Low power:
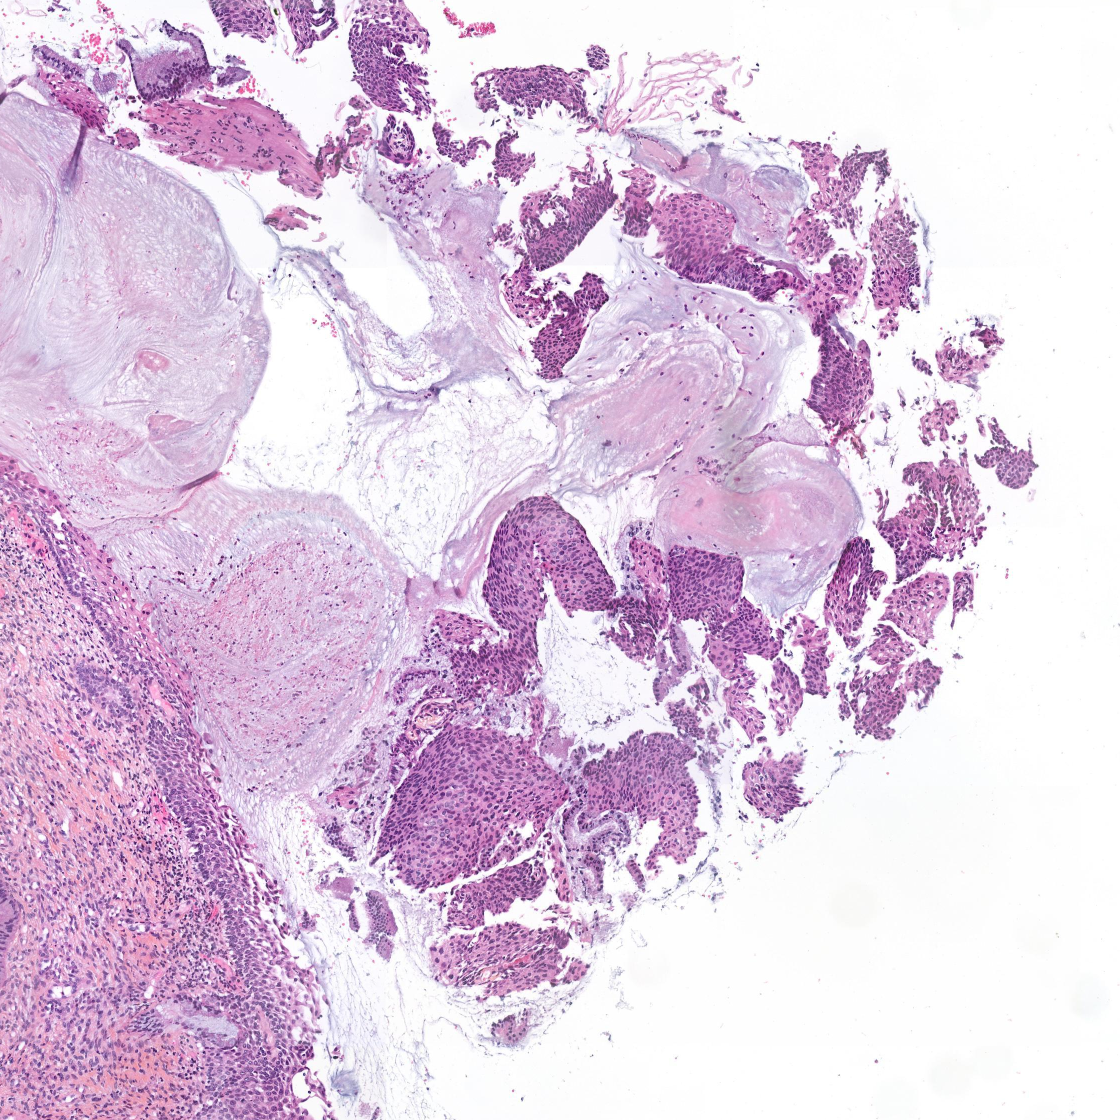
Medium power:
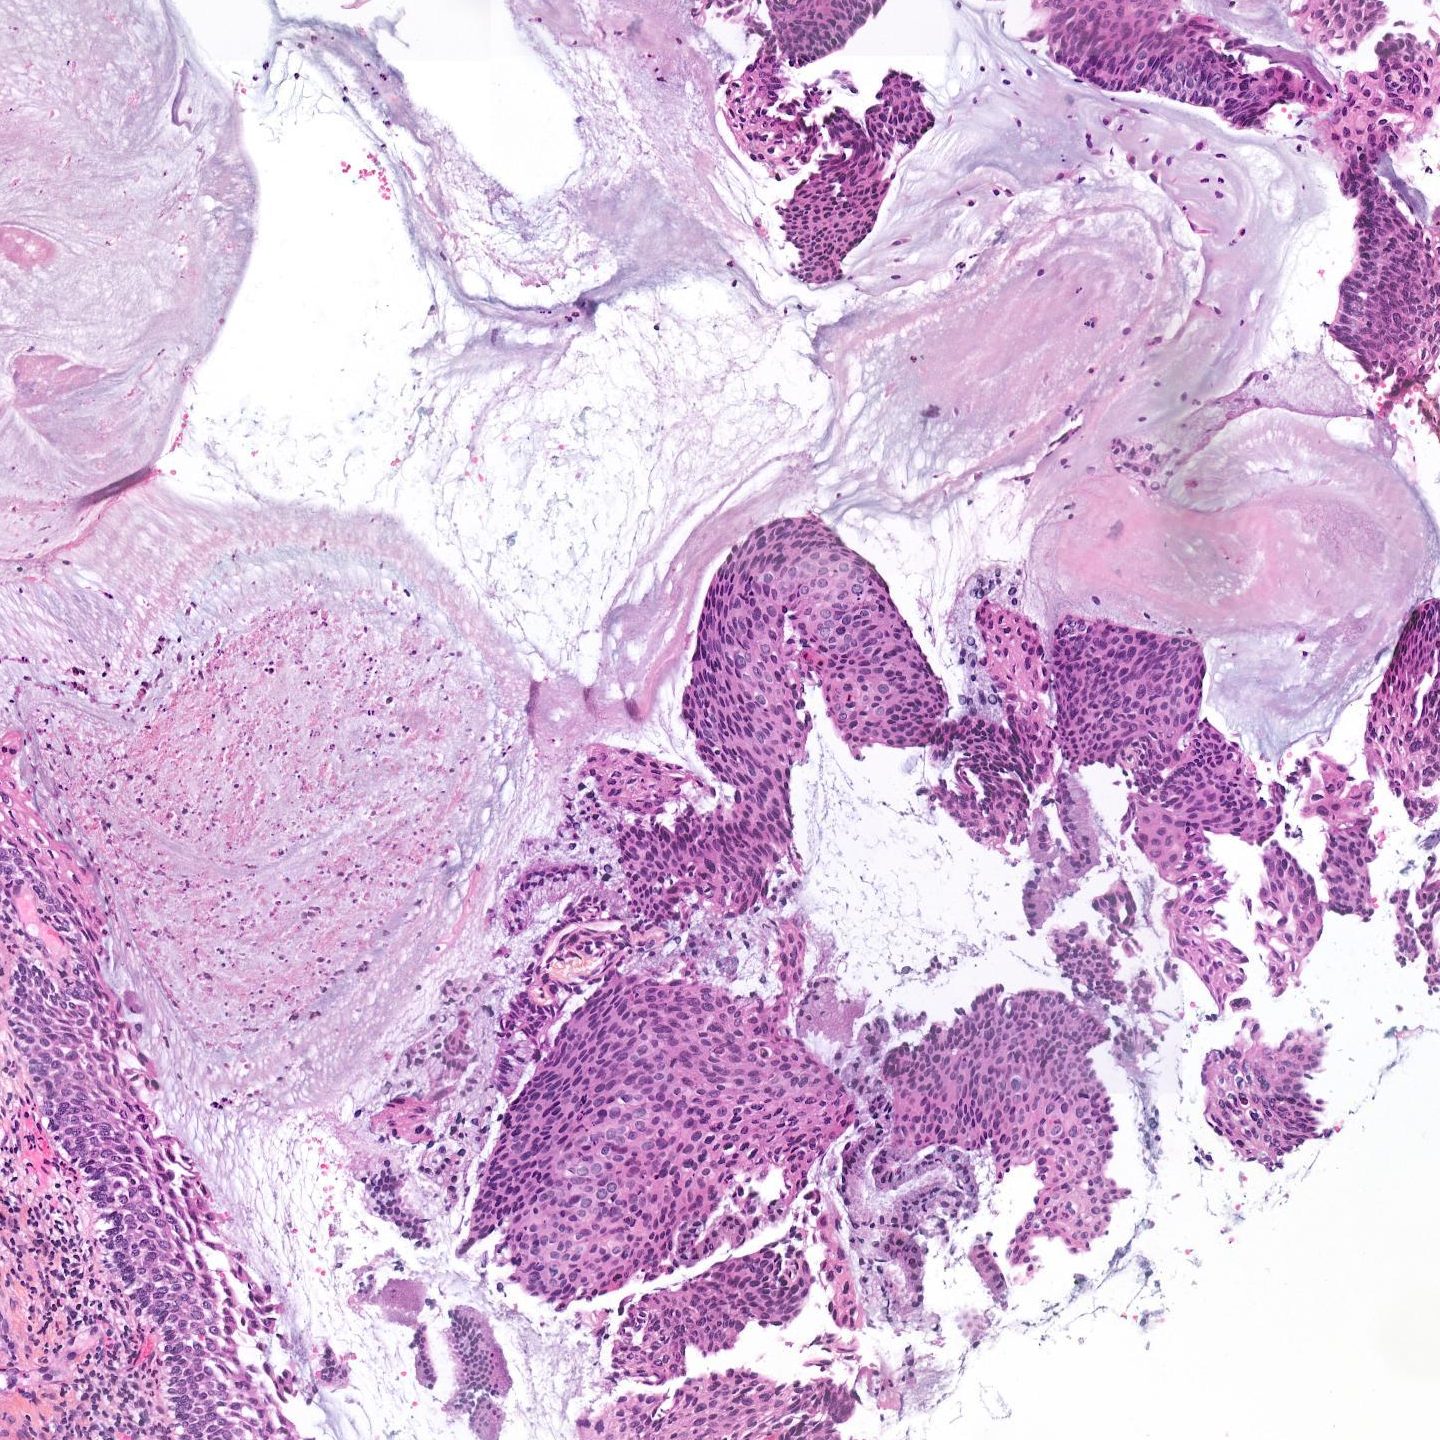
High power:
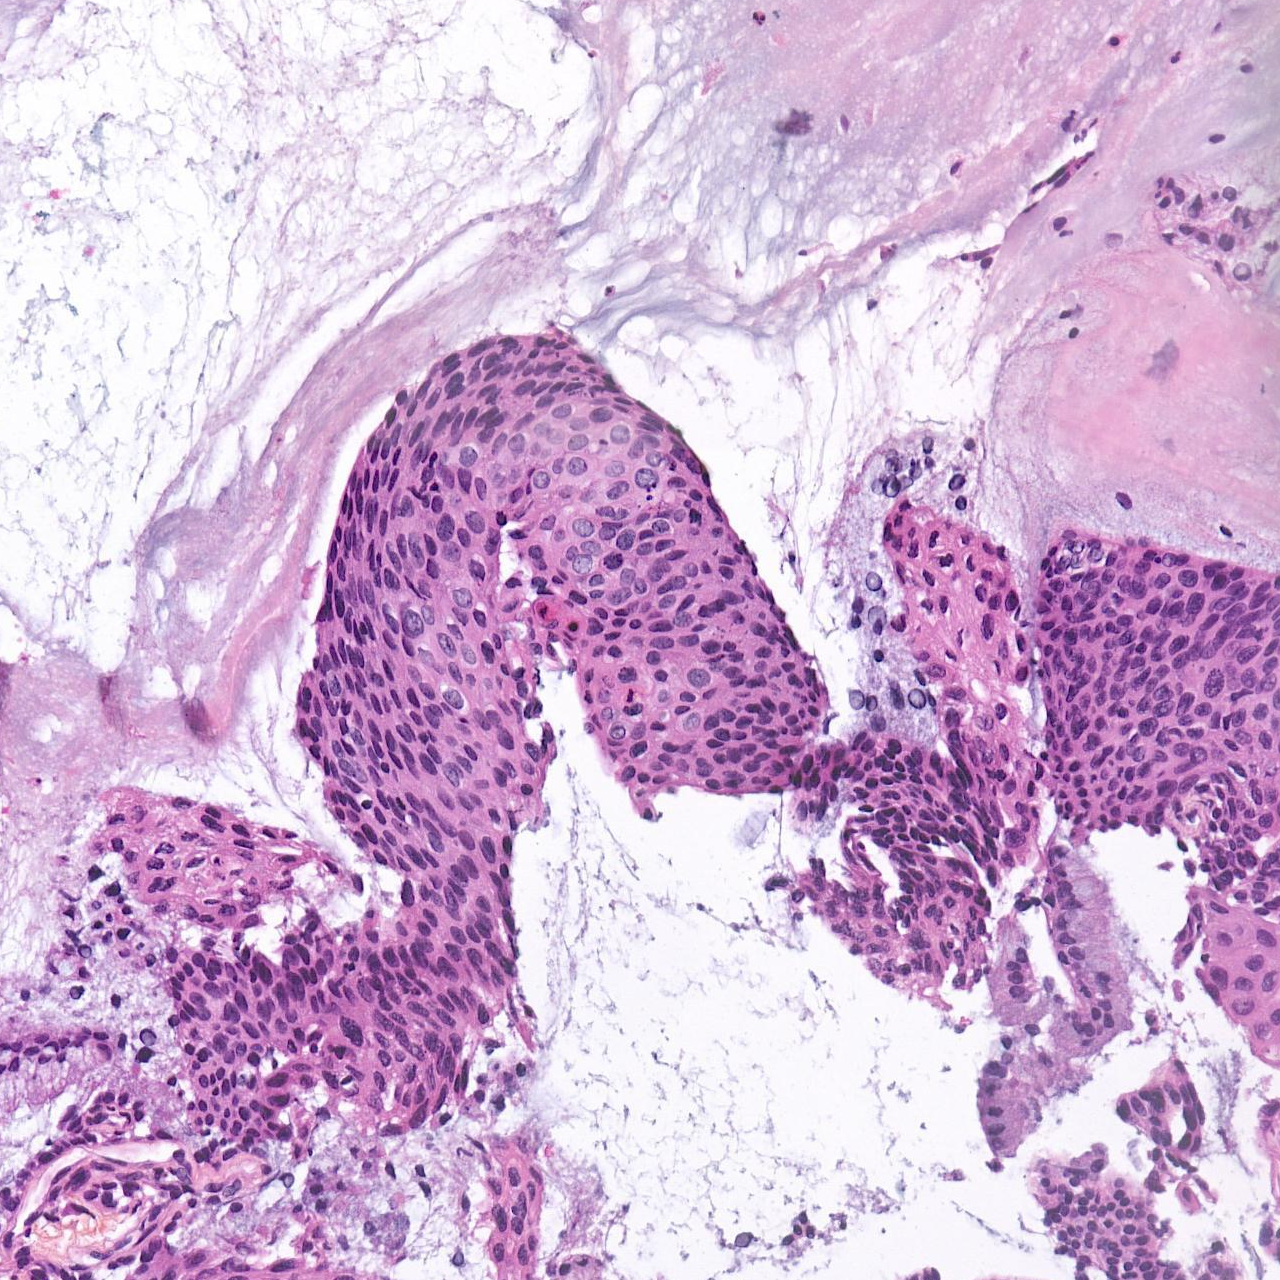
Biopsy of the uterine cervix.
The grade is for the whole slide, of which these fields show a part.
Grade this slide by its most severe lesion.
Slide grade: high-grade squamous intraepithelial lesion.